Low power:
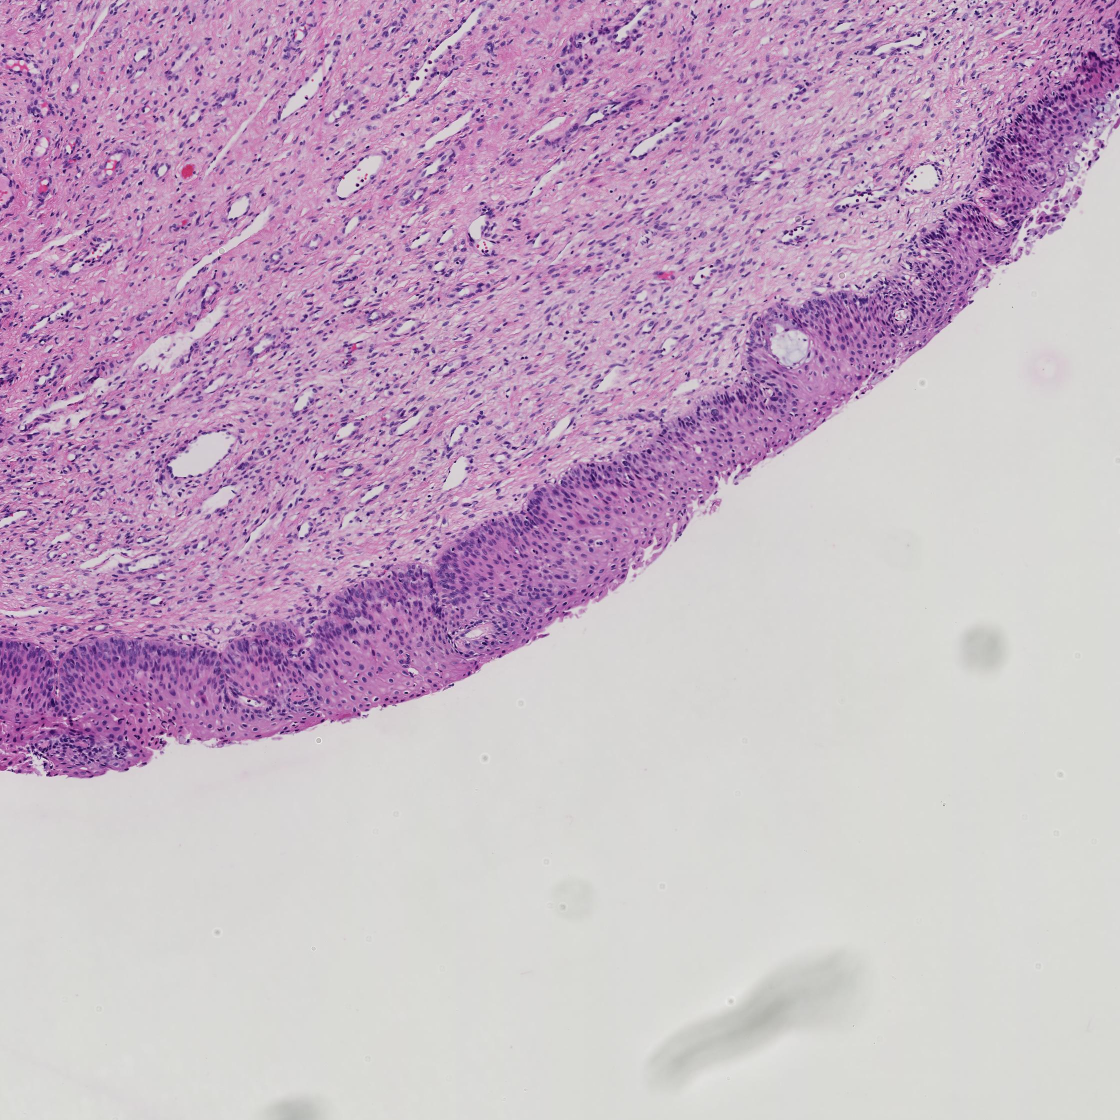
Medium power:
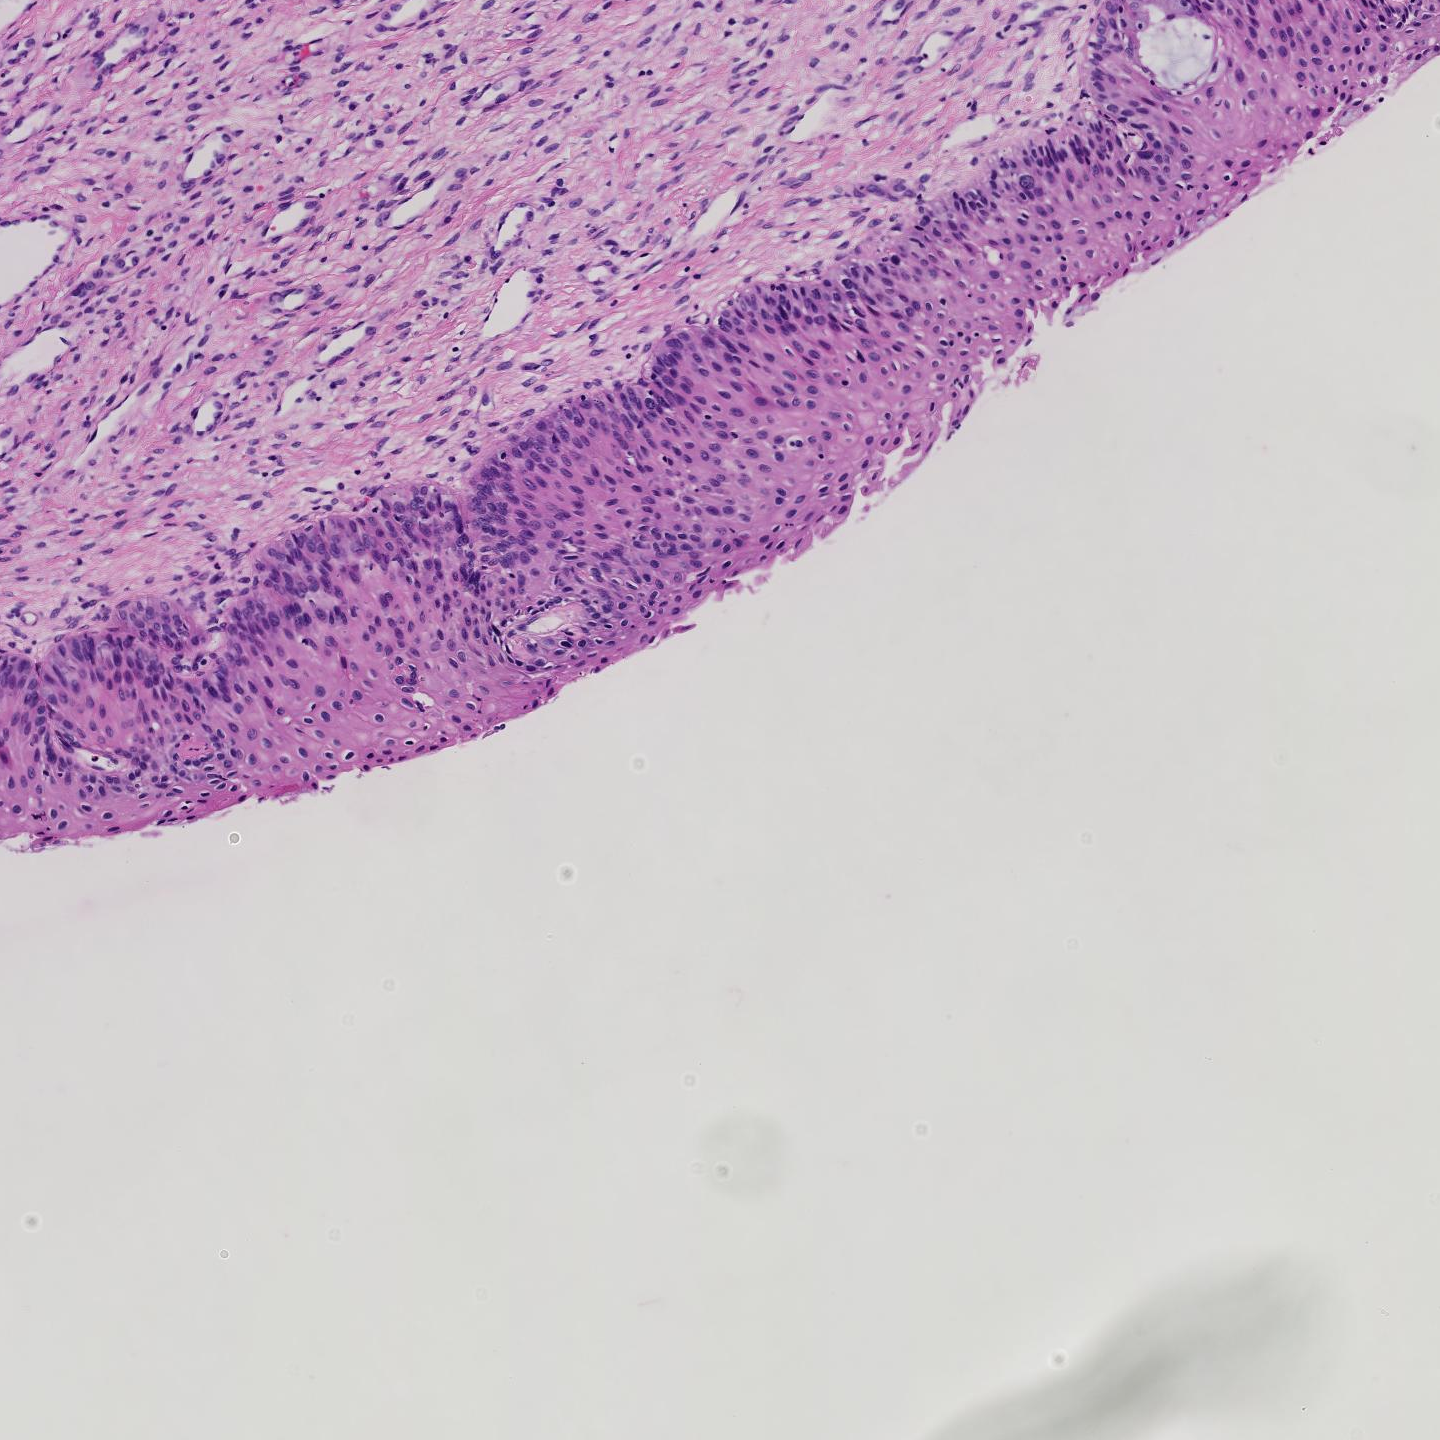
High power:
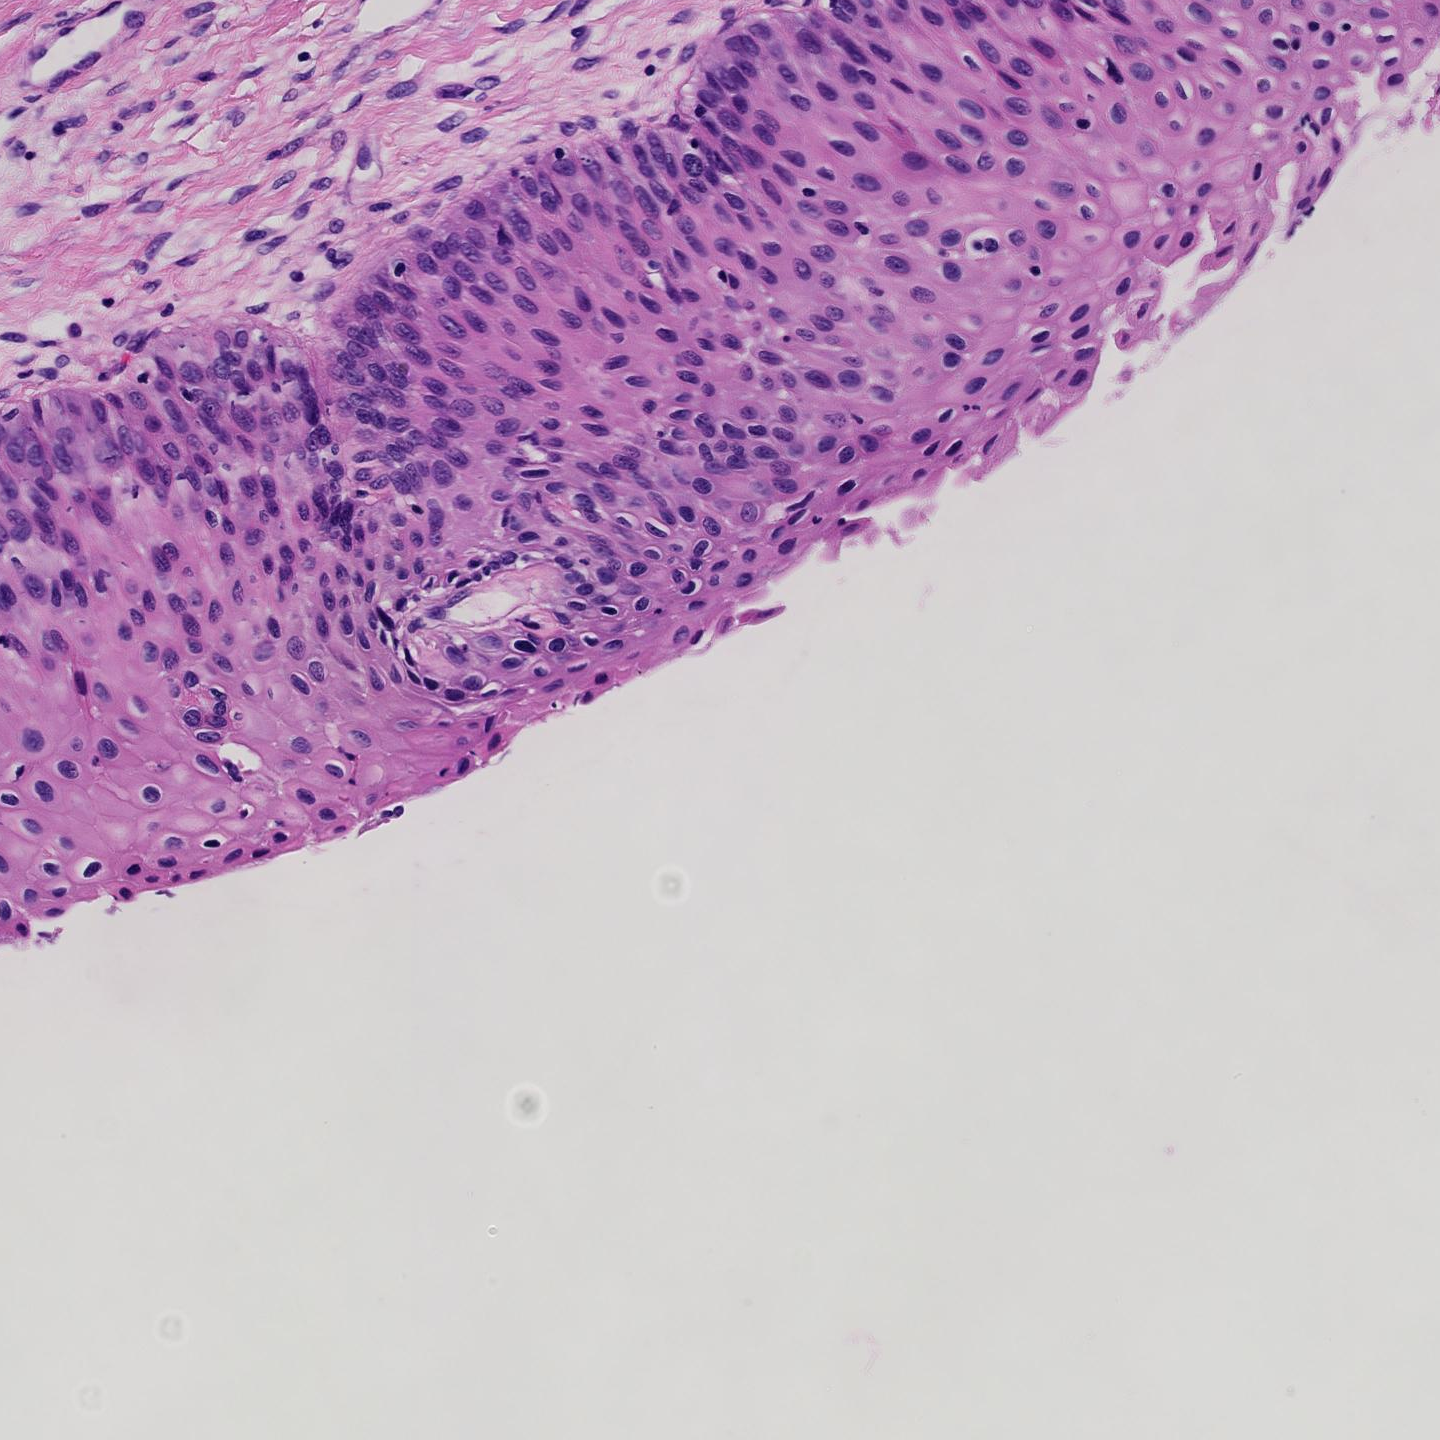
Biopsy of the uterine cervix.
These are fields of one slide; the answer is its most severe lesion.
Most severe finding on the slide: LSIL (low-grade squamous intraepithelial lesion).